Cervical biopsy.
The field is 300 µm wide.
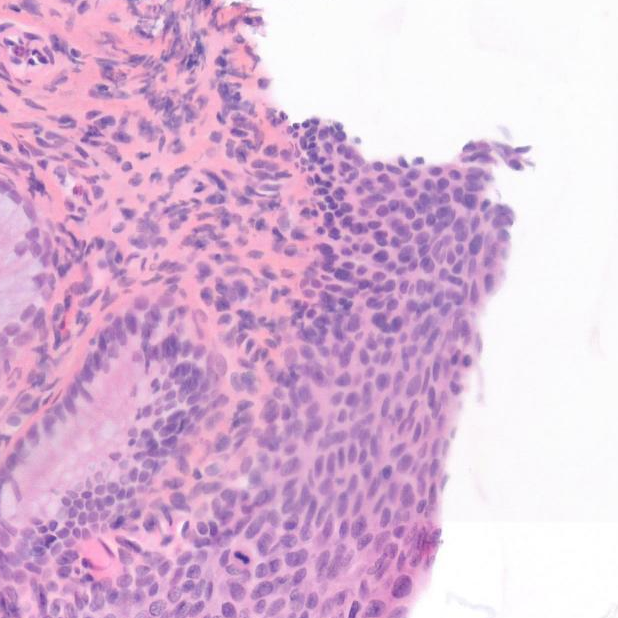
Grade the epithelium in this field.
HSIL (high-grade squamous intraepithelial lesion).